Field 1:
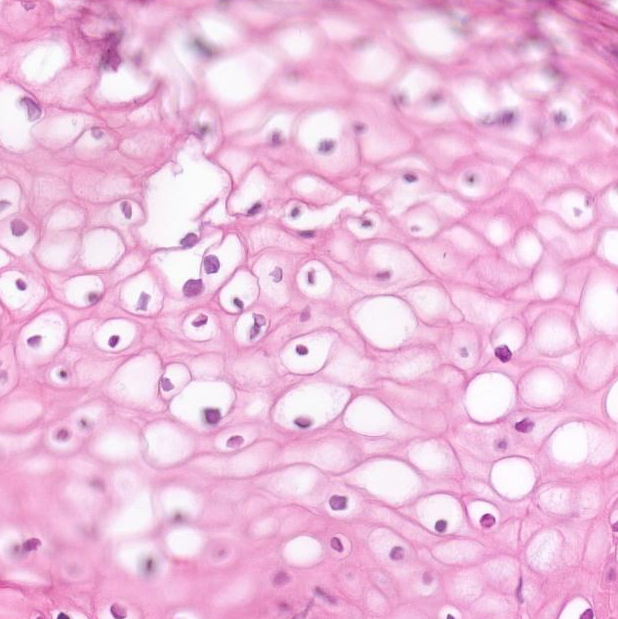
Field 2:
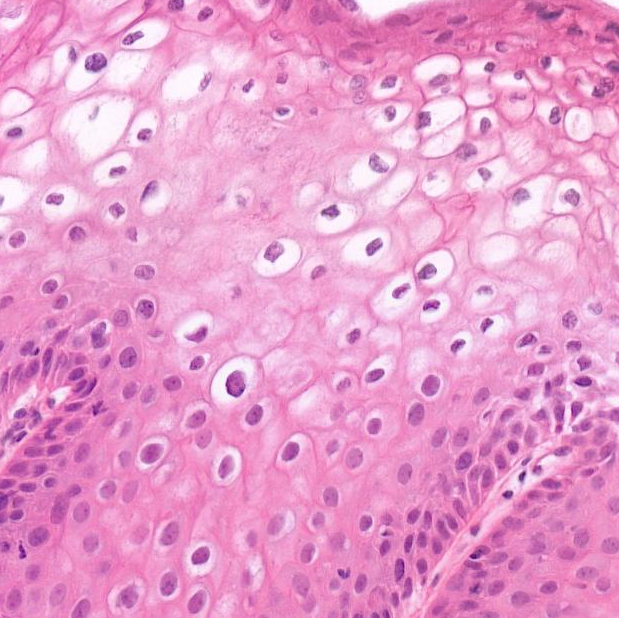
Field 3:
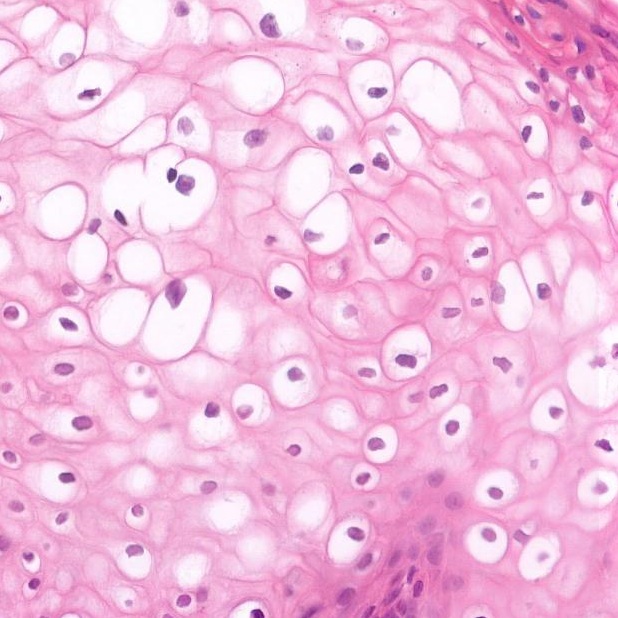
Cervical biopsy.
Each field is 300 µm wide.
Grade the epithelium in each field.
Field 1: LSIL (low-grade squamous intraepithelial lesion).
Field 2: LSIL (low-grade squamous intraepithelial lesion).
Field 3: LSIL (low-grade squamous intraepithelial lesion).